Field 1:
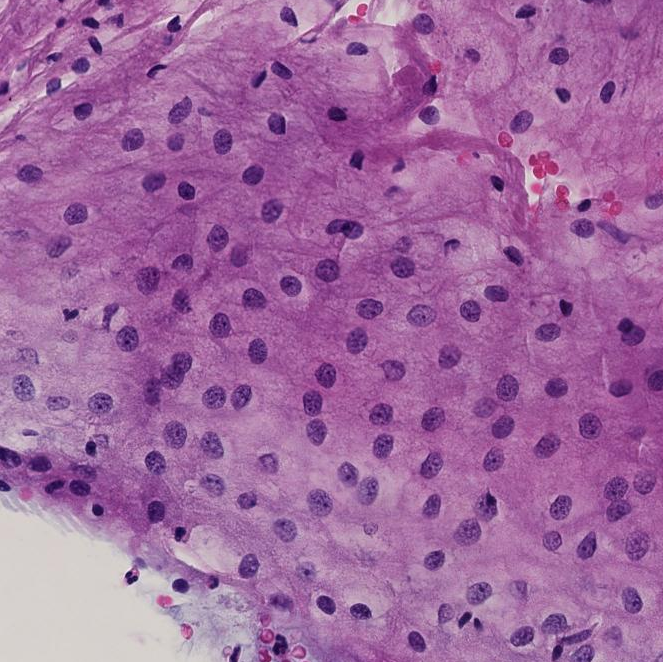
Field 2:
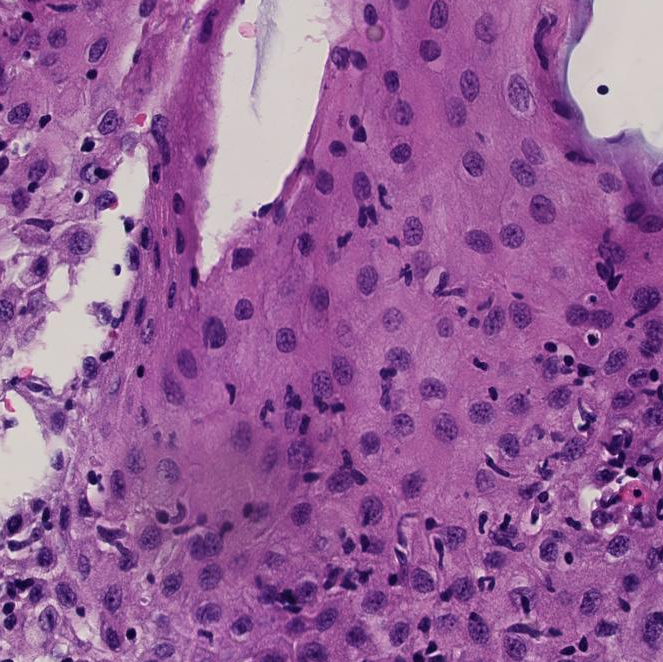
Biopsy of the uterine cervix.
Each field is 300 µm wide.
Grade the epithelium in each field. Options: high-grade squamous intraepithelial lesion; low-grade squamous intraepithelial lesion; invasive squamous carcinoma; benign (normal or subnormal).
Field 1: benign (normal or subnormal).
Field 2: benign (normal or subnormal).